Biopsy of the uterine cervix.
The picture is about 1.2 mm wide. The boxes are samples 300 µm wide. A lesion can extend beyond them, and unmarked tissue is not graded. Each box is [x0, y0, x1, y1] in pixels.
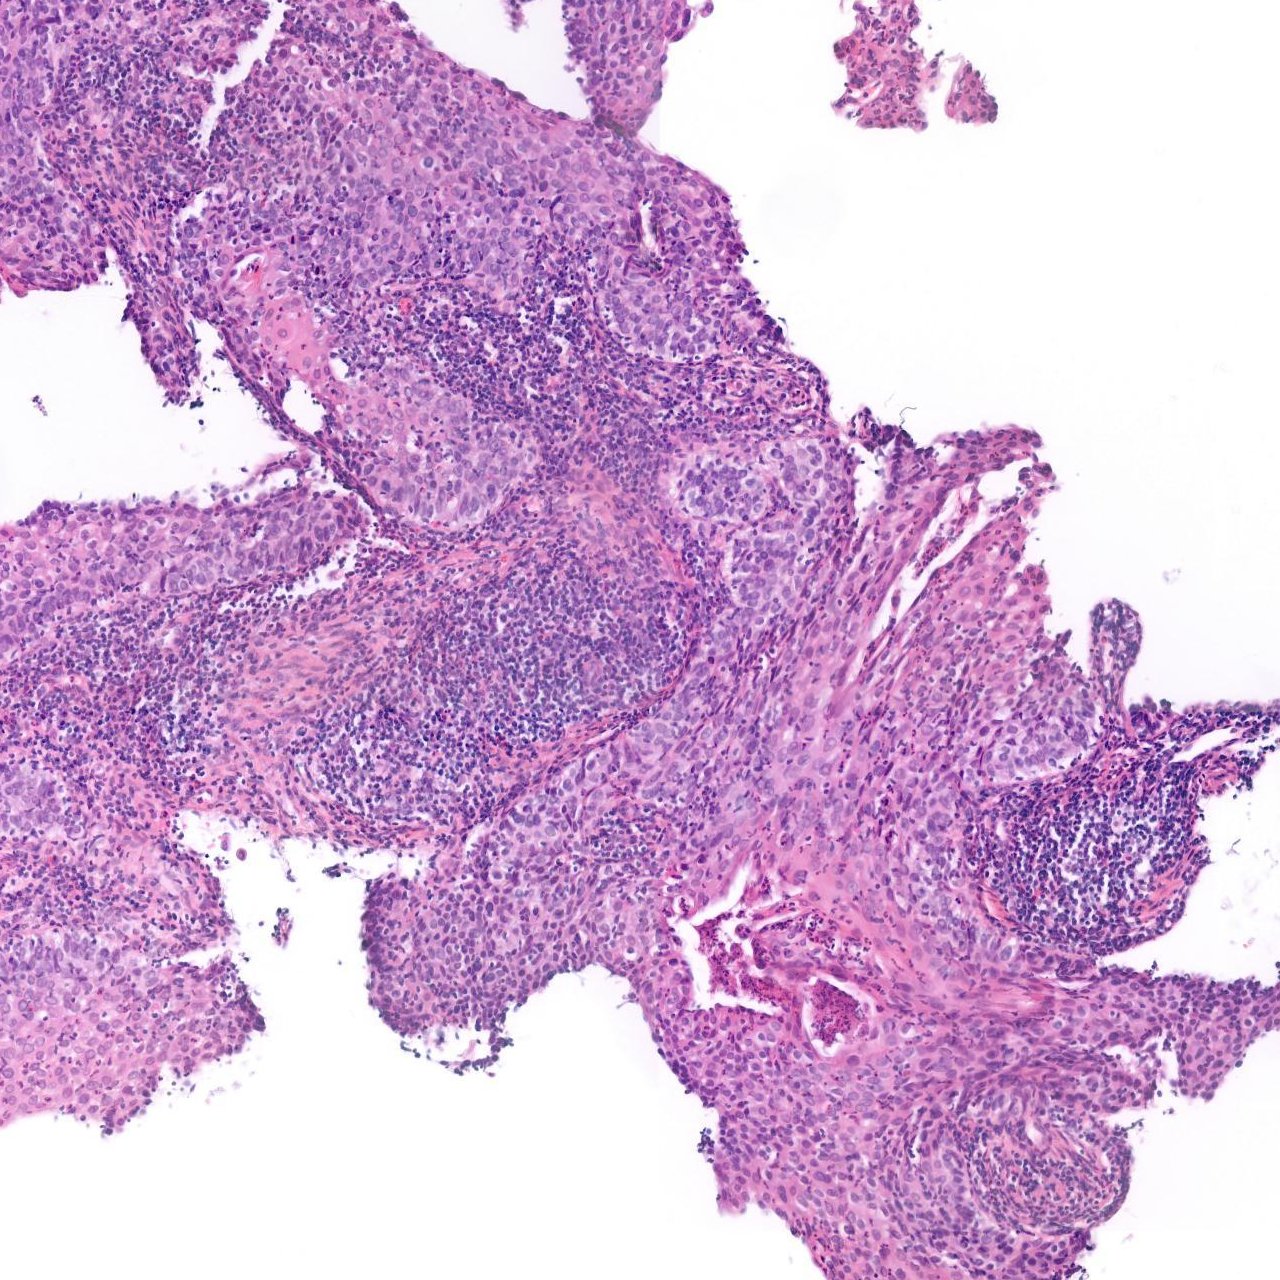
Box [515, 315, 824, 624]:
Invasive squamous carcinoma.
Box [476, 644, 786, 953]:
Invasive squamous carcinoma.